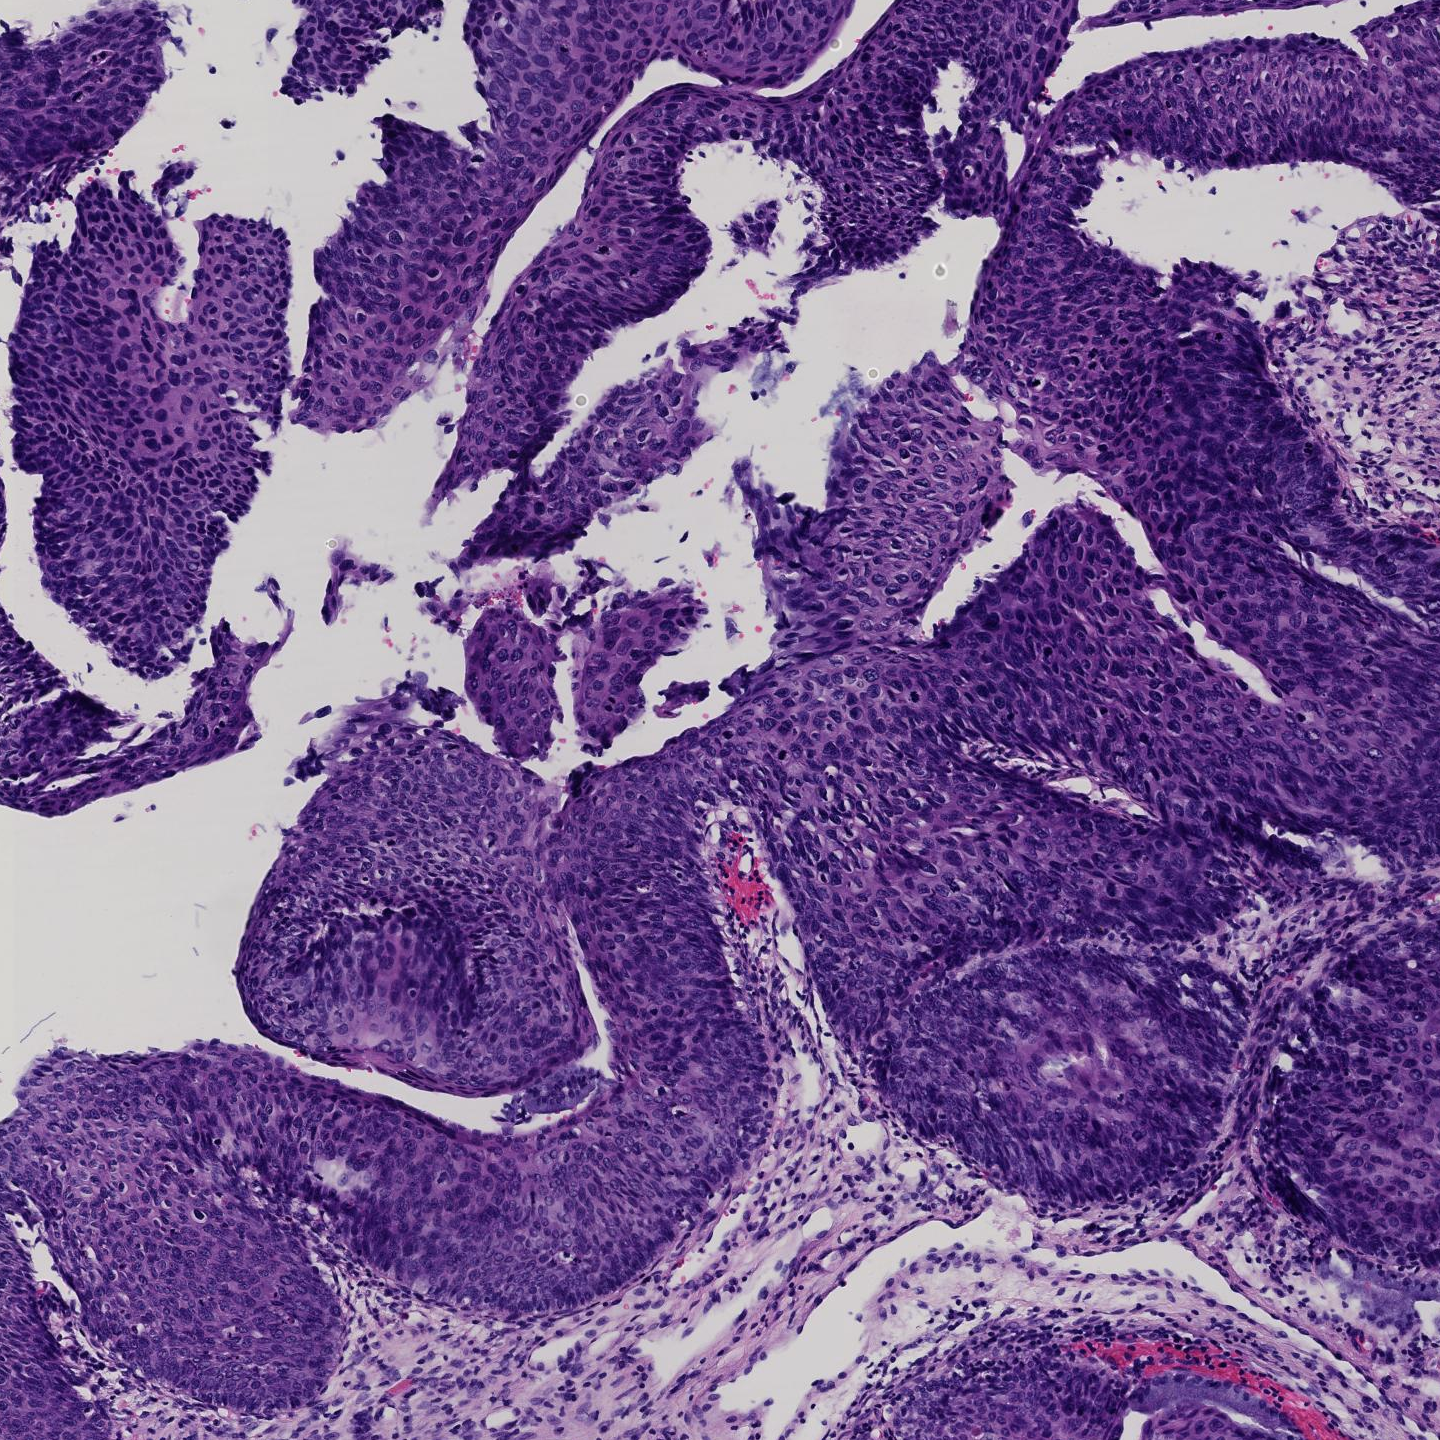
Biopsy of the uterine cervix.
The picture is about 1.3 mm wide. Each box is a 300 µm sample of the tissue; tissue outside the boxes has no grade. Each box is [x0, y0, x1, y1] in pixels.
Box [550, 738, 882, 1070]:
High-grade squamous intraepithelial lesion.
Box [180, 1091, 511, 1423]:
High-grade squamous intraepithelial lesion.